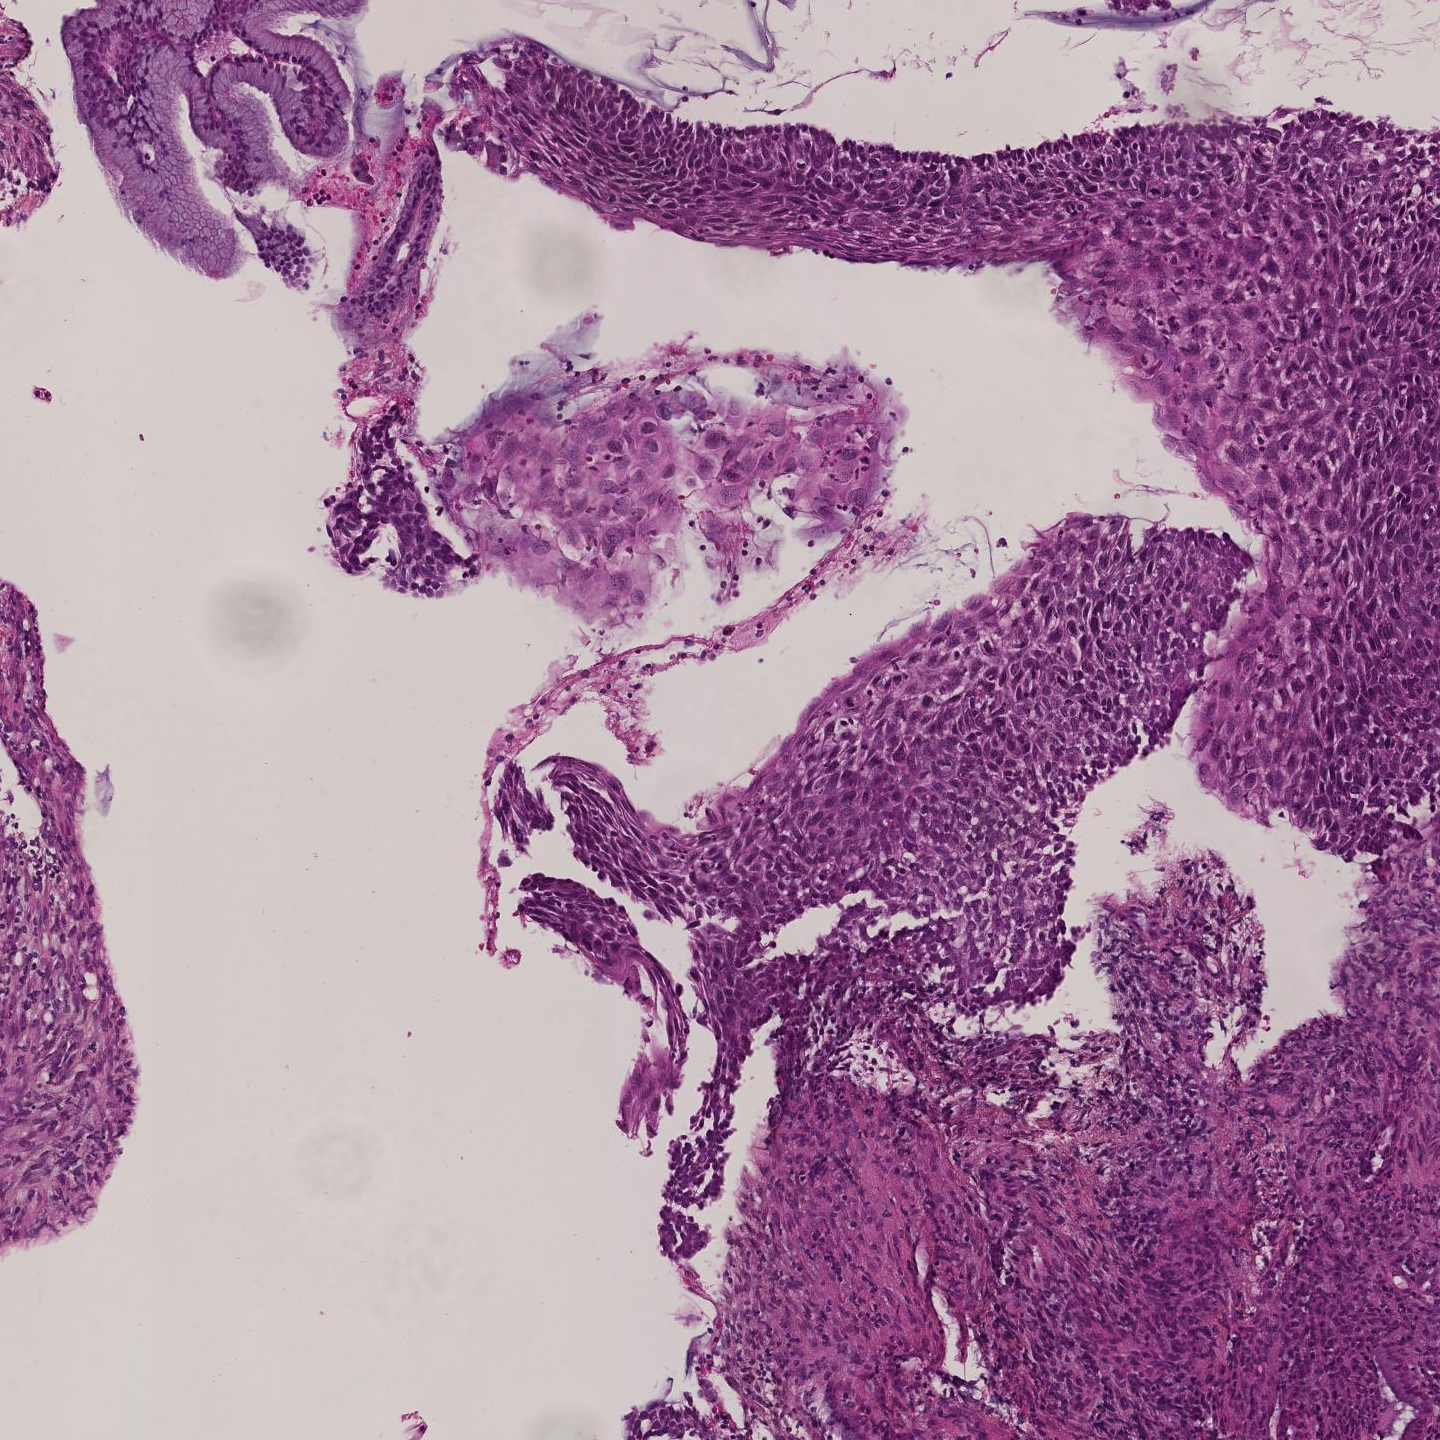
Biopsy of the uterine cervix.
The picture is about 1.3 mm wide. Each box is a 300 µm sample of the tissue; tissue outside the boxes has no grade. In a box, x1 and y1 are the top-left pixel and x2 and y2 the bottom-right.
HSIL (high-grade squamous intraepithelial lesion): x1=951 y1=528 x2=1282 y2=859; x1=753 y1=706 x2=1084 y2=1037